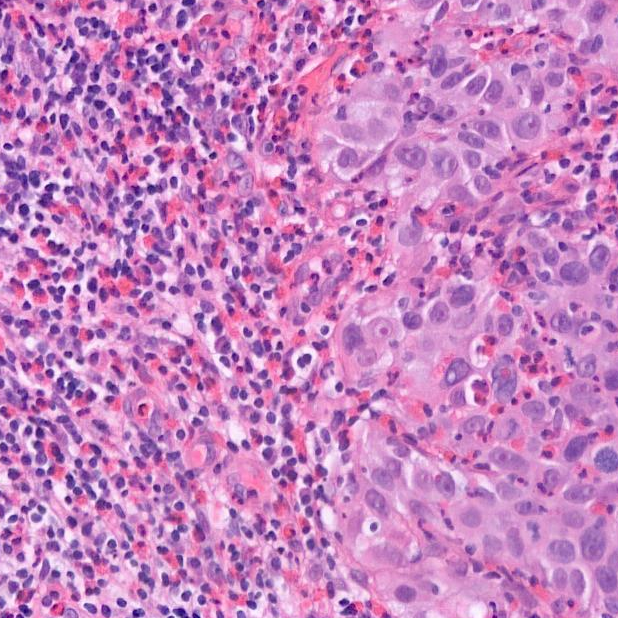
Biopsy of the uterine cervix.
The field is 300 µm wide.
Invasive squamous carcinoma.